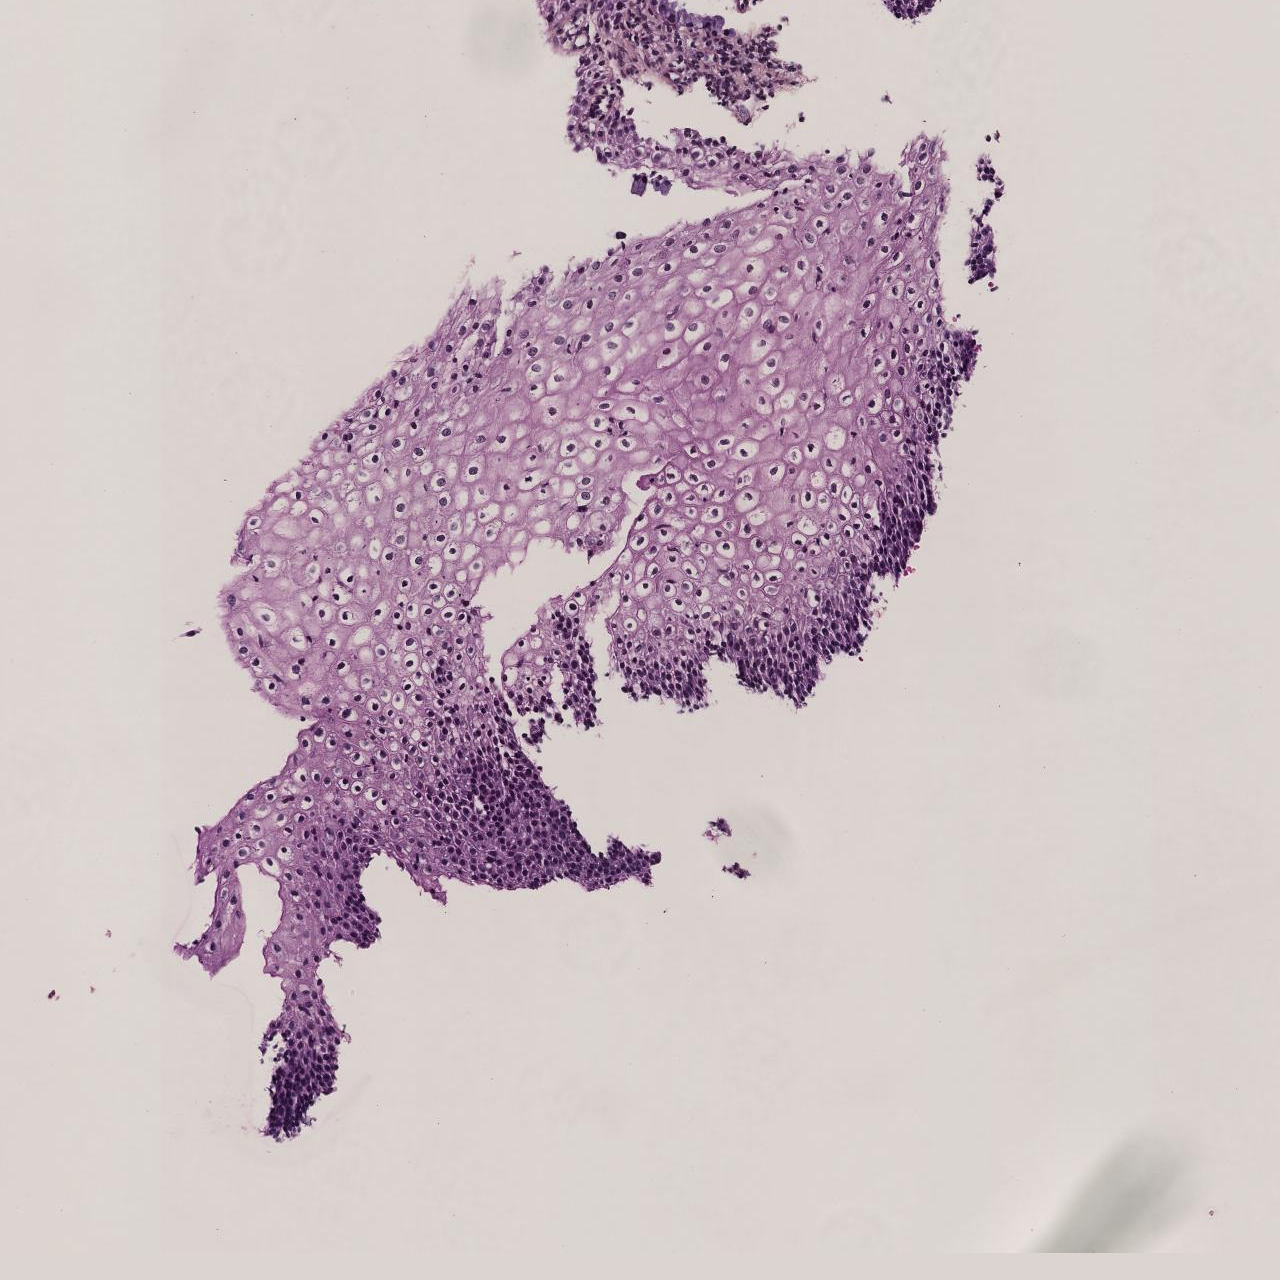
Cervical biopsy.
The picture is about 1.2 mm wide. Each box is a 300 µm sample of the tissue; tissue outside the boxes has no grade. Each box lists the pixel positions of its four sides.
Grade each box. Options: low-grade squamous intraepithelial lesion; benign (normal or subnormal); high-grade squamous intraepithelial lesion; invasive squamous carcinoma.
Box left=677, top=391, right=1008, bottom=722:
Benign (normal or subnormal).
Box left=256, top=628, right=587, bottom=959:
Benign (normal or subnormal).